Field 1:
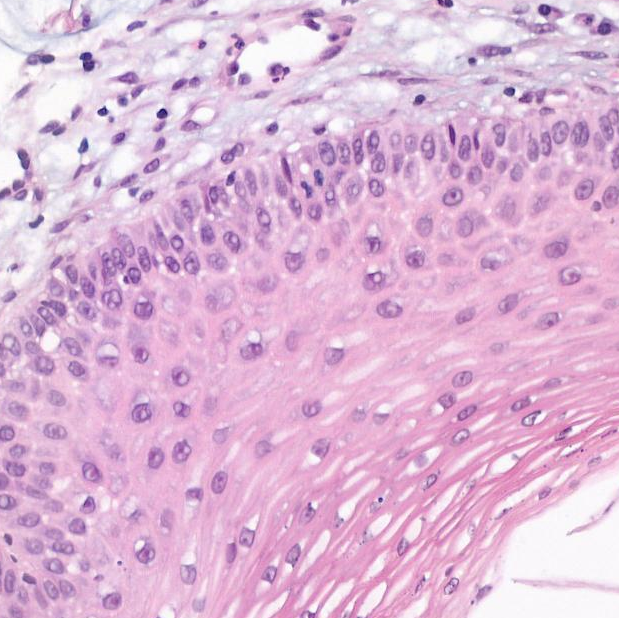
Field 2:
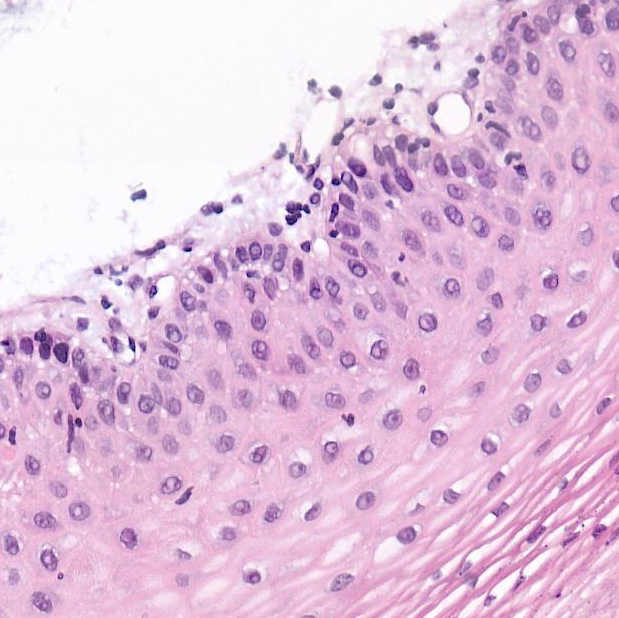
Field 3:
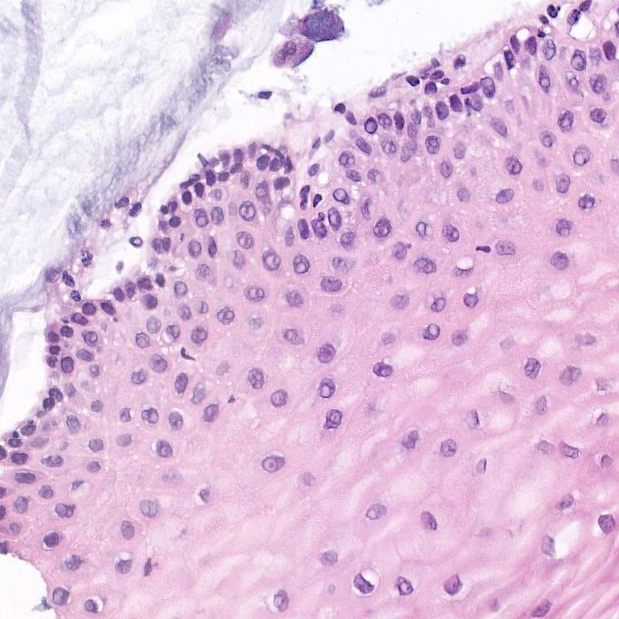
Biopsy of the uterine cervix.
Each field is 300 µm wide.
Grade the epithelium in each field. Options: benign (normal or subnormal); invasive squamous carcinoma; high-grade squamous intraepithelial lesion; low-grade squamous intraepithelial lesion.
Field 1: benign (normal or subnormal).
Field 2: benign (normal or subnormal).
Field 3: benign (normal or subnormal).